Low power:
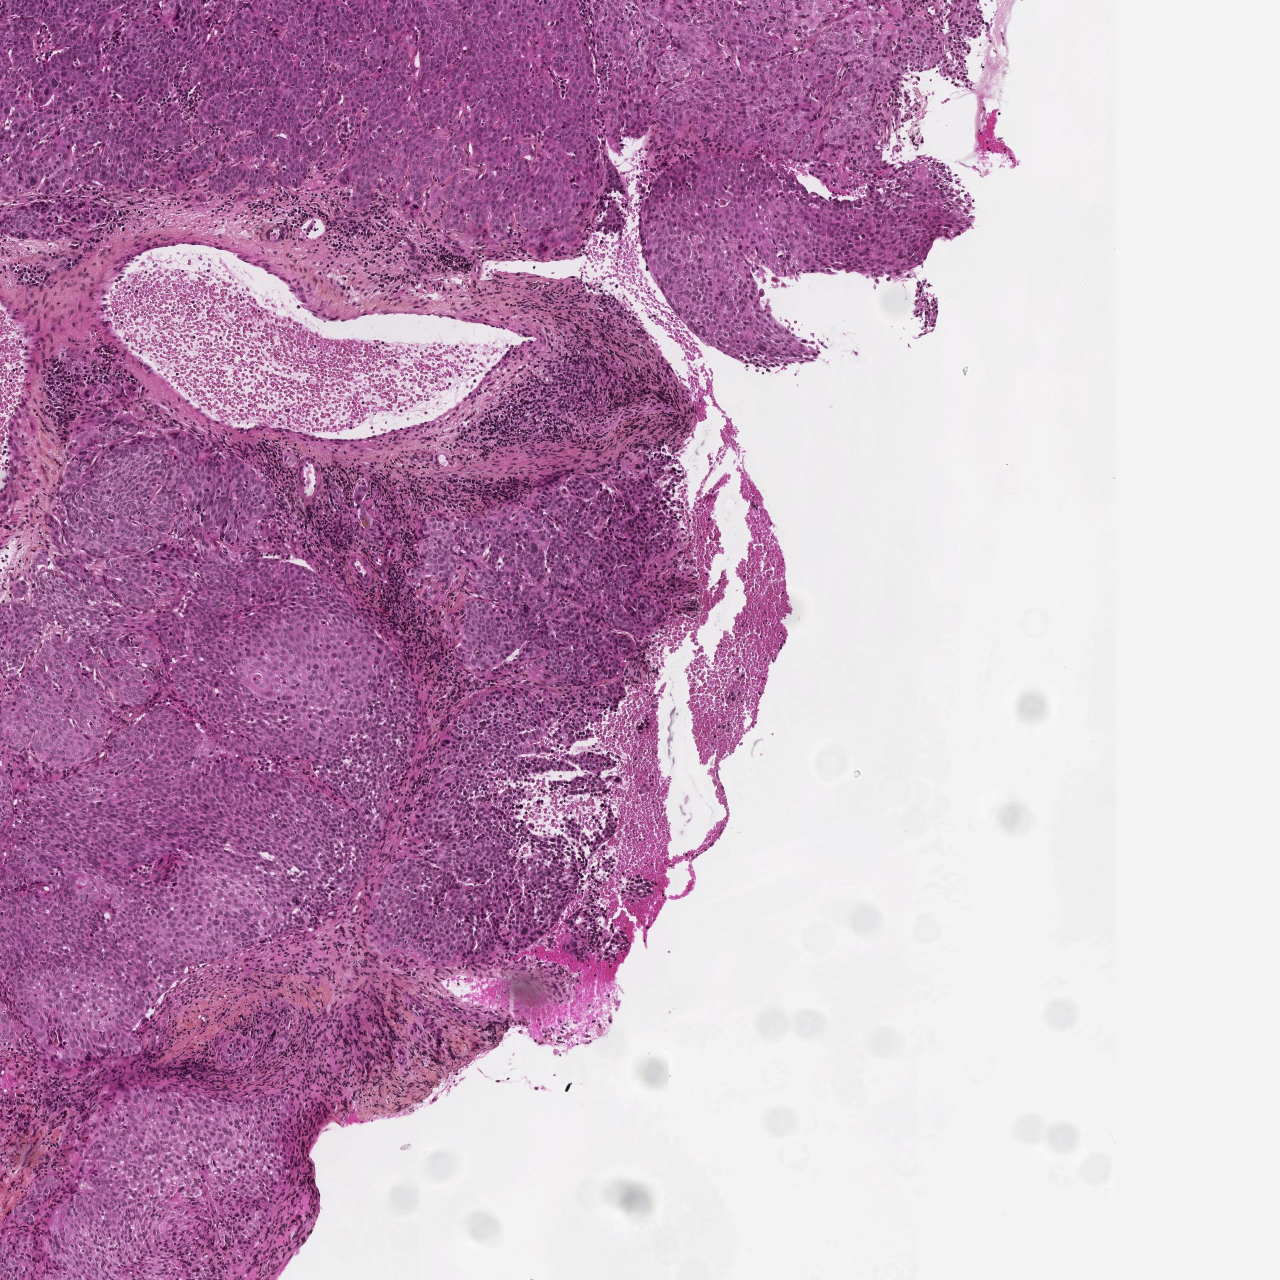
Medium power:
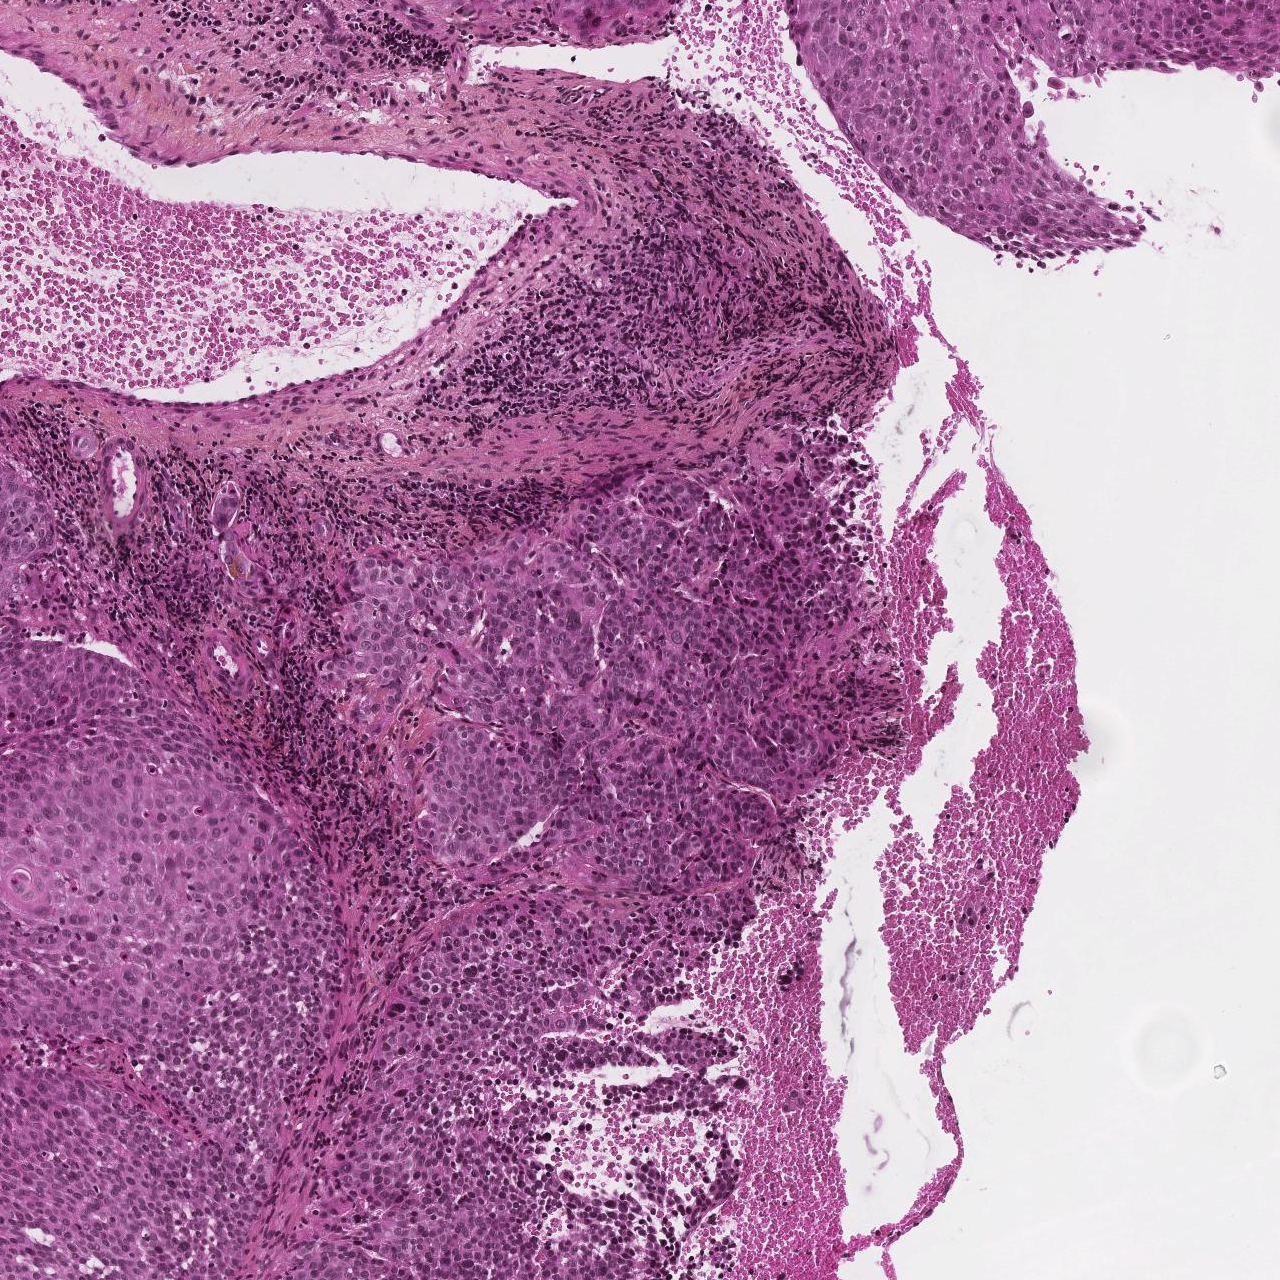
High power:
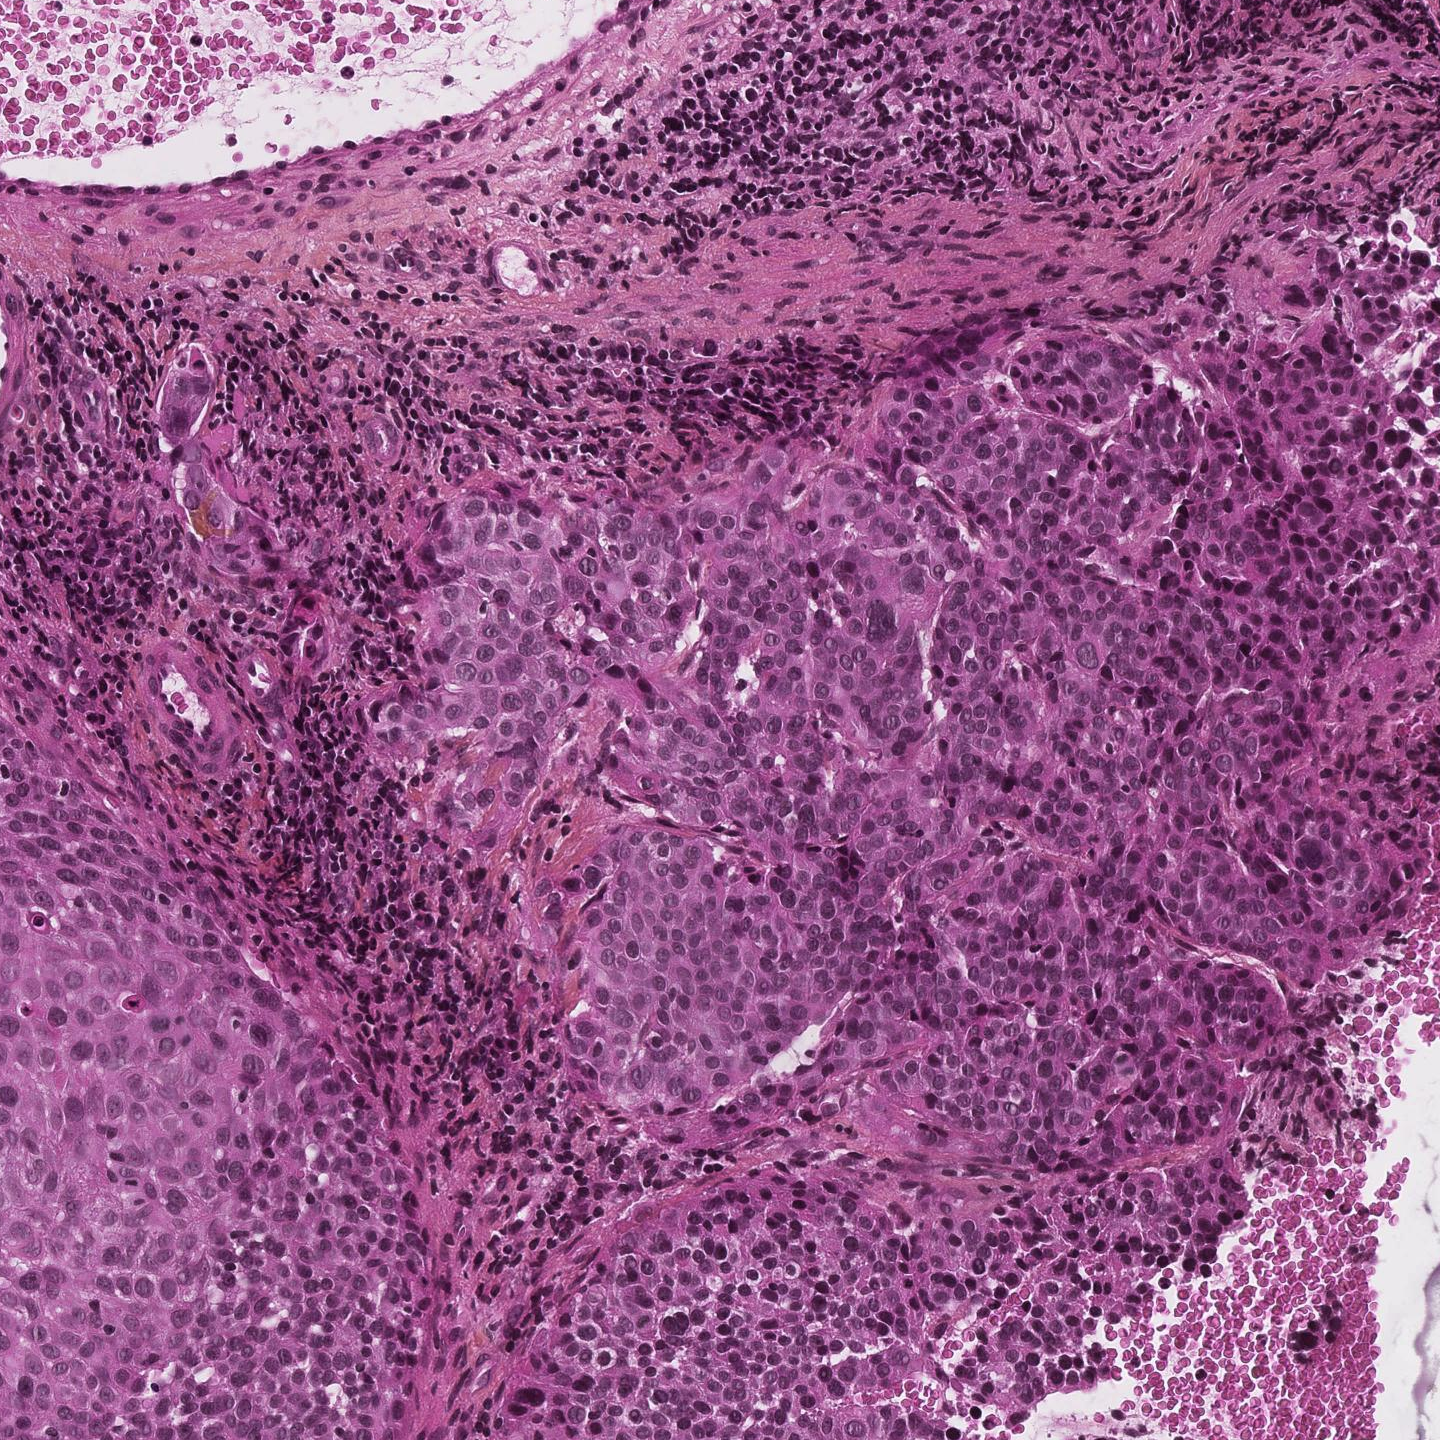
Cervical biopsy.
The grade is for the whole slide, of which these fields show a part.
Most severe finding on the slide: invasive squamous carcinoma.